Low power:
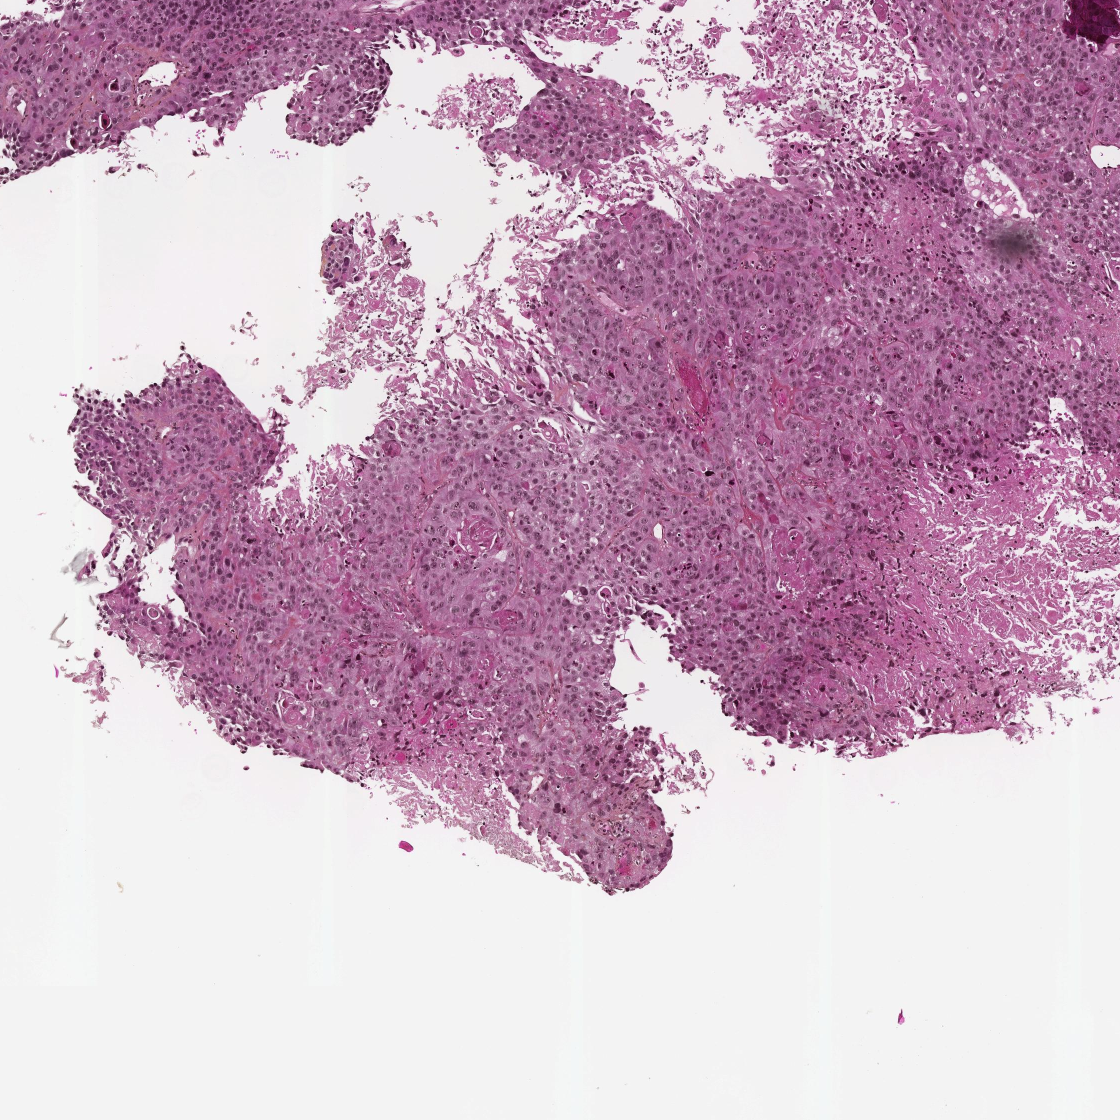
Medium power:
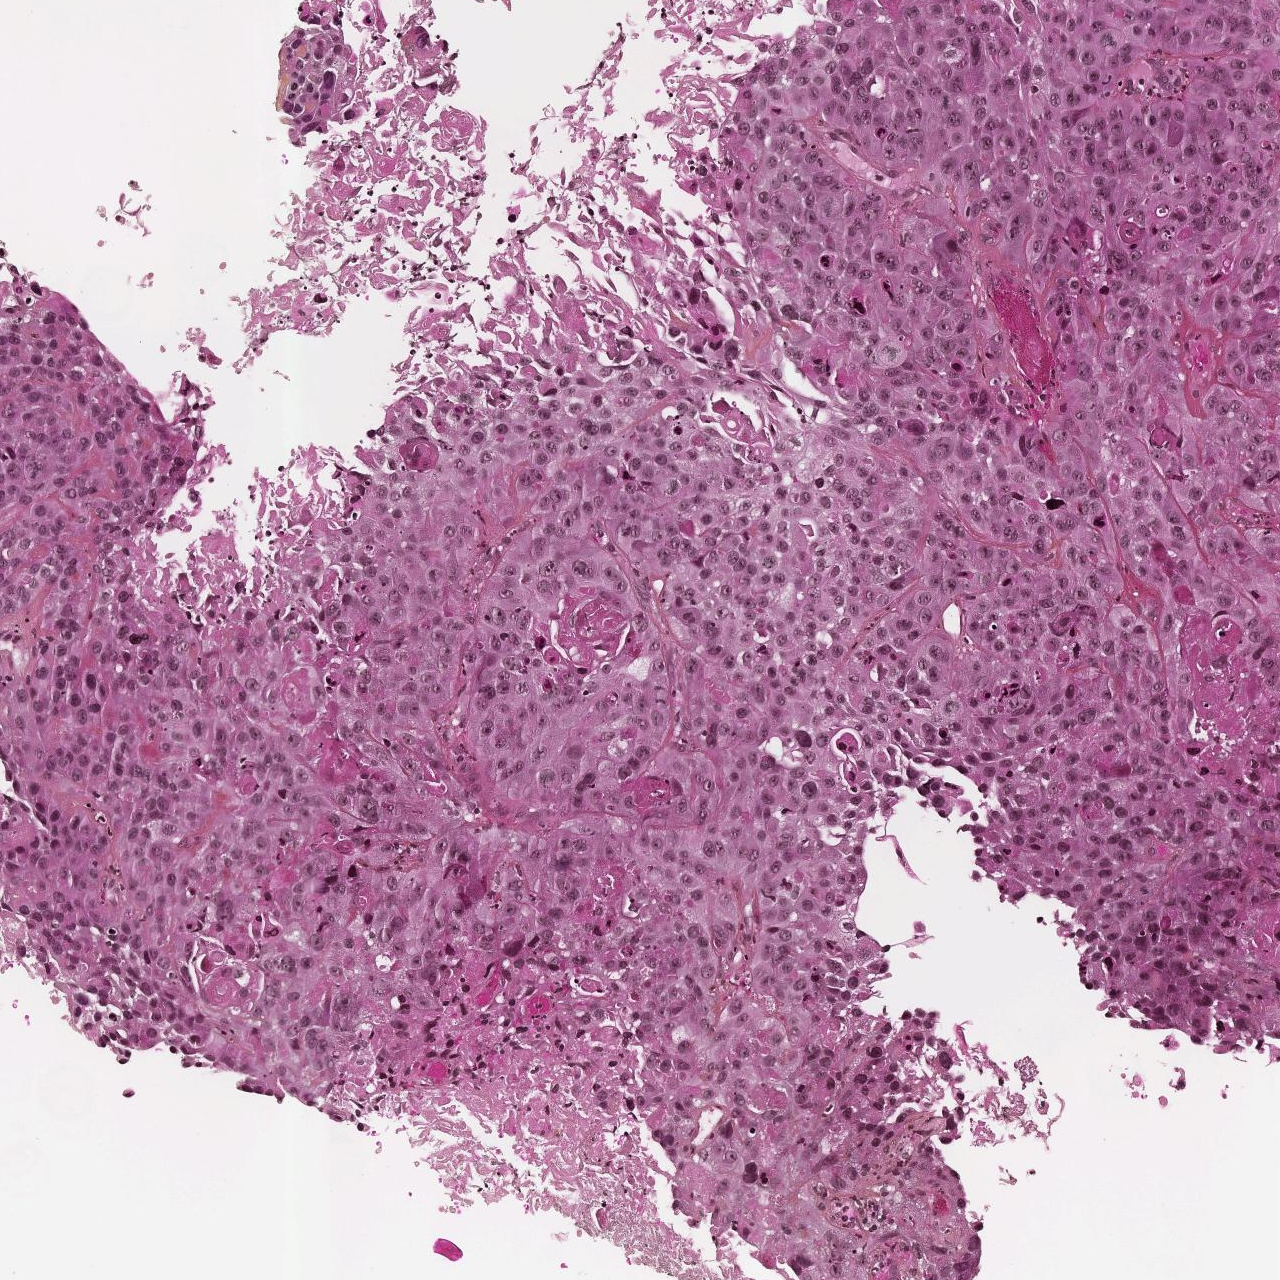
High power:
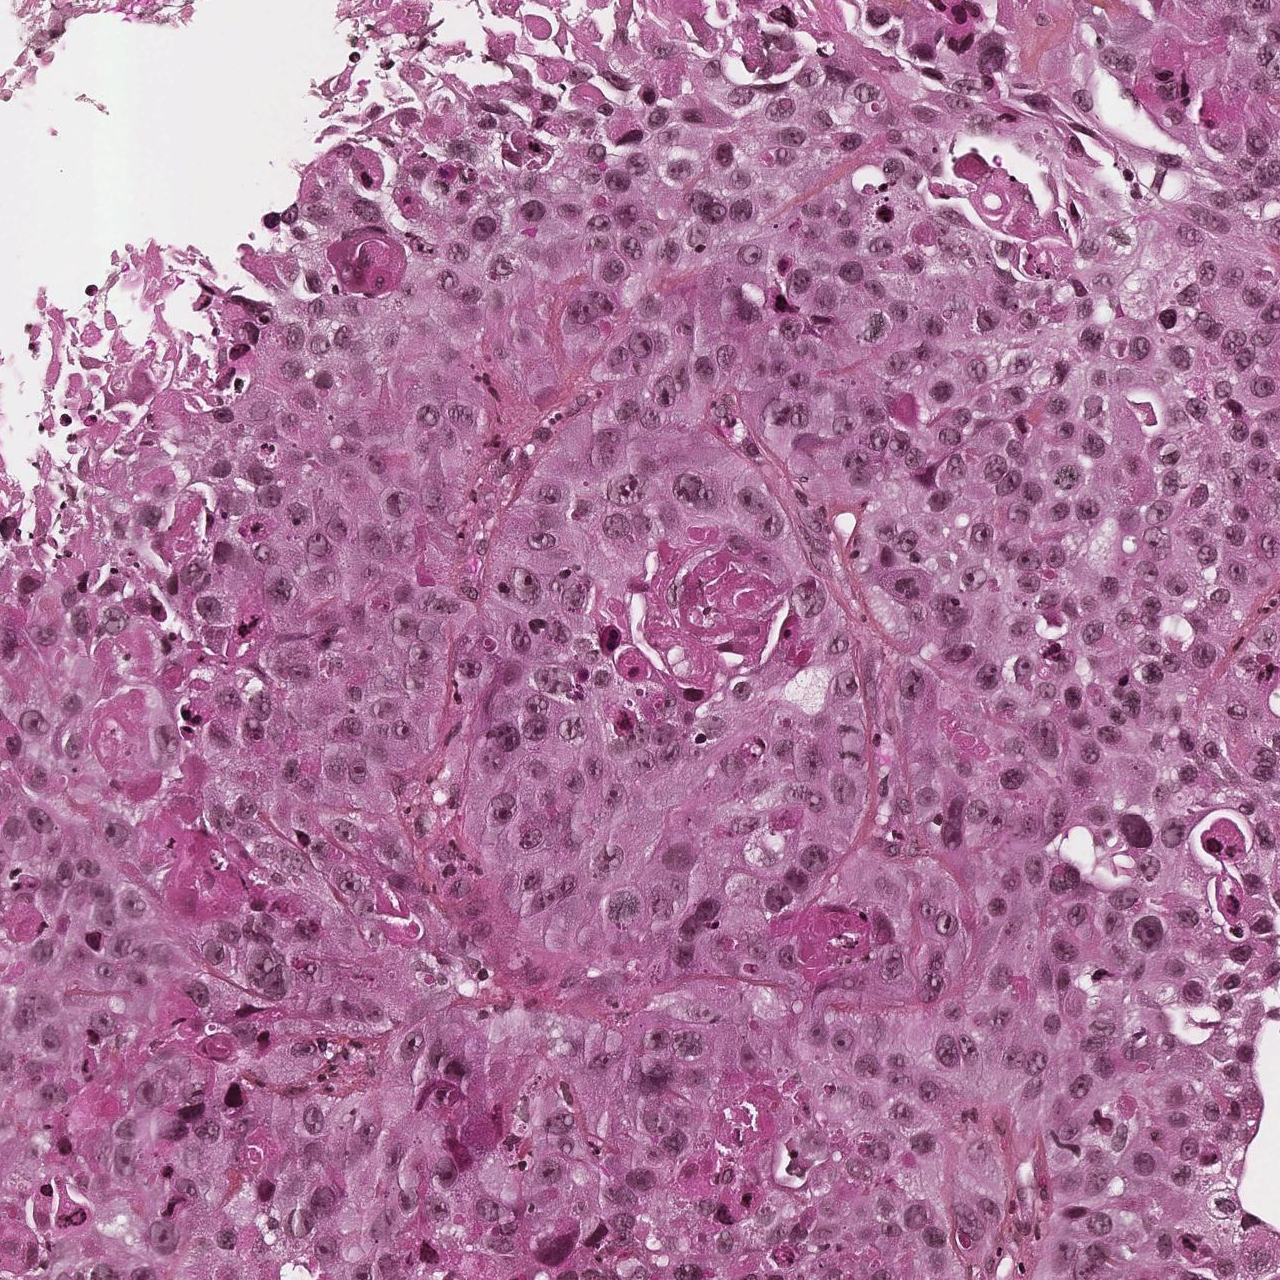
Biopsy of the uterine cervix.
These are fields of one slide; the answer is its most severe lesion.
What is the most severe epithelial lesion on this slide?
Most severe finding on the slide: invasive squamous carcinoma.